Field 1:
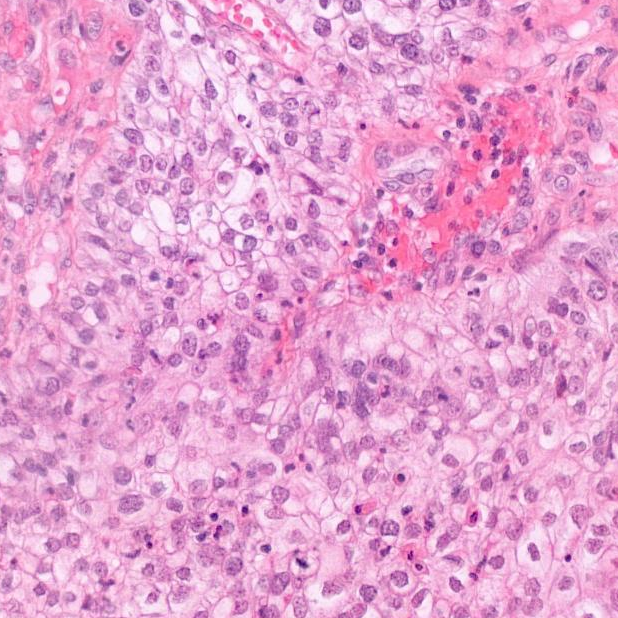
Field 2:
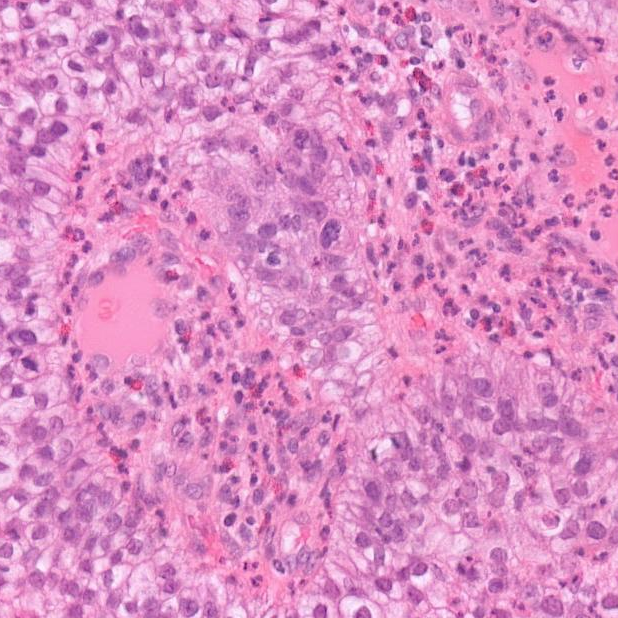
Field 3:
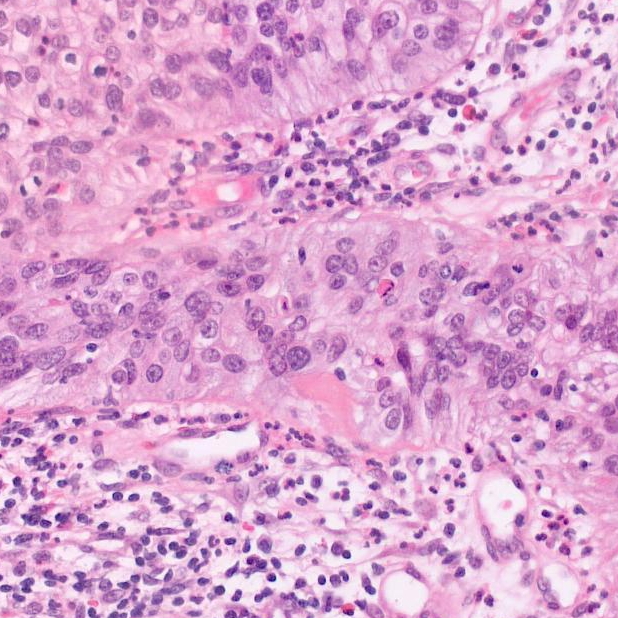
Cervical biopsy.
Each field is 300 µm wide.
Field 1: invasive cancer (squamous carcinoma).
Field 2: invasive cancer (squamous carcinoma).
Field 3: invasive cancer (squamous carcinoma).